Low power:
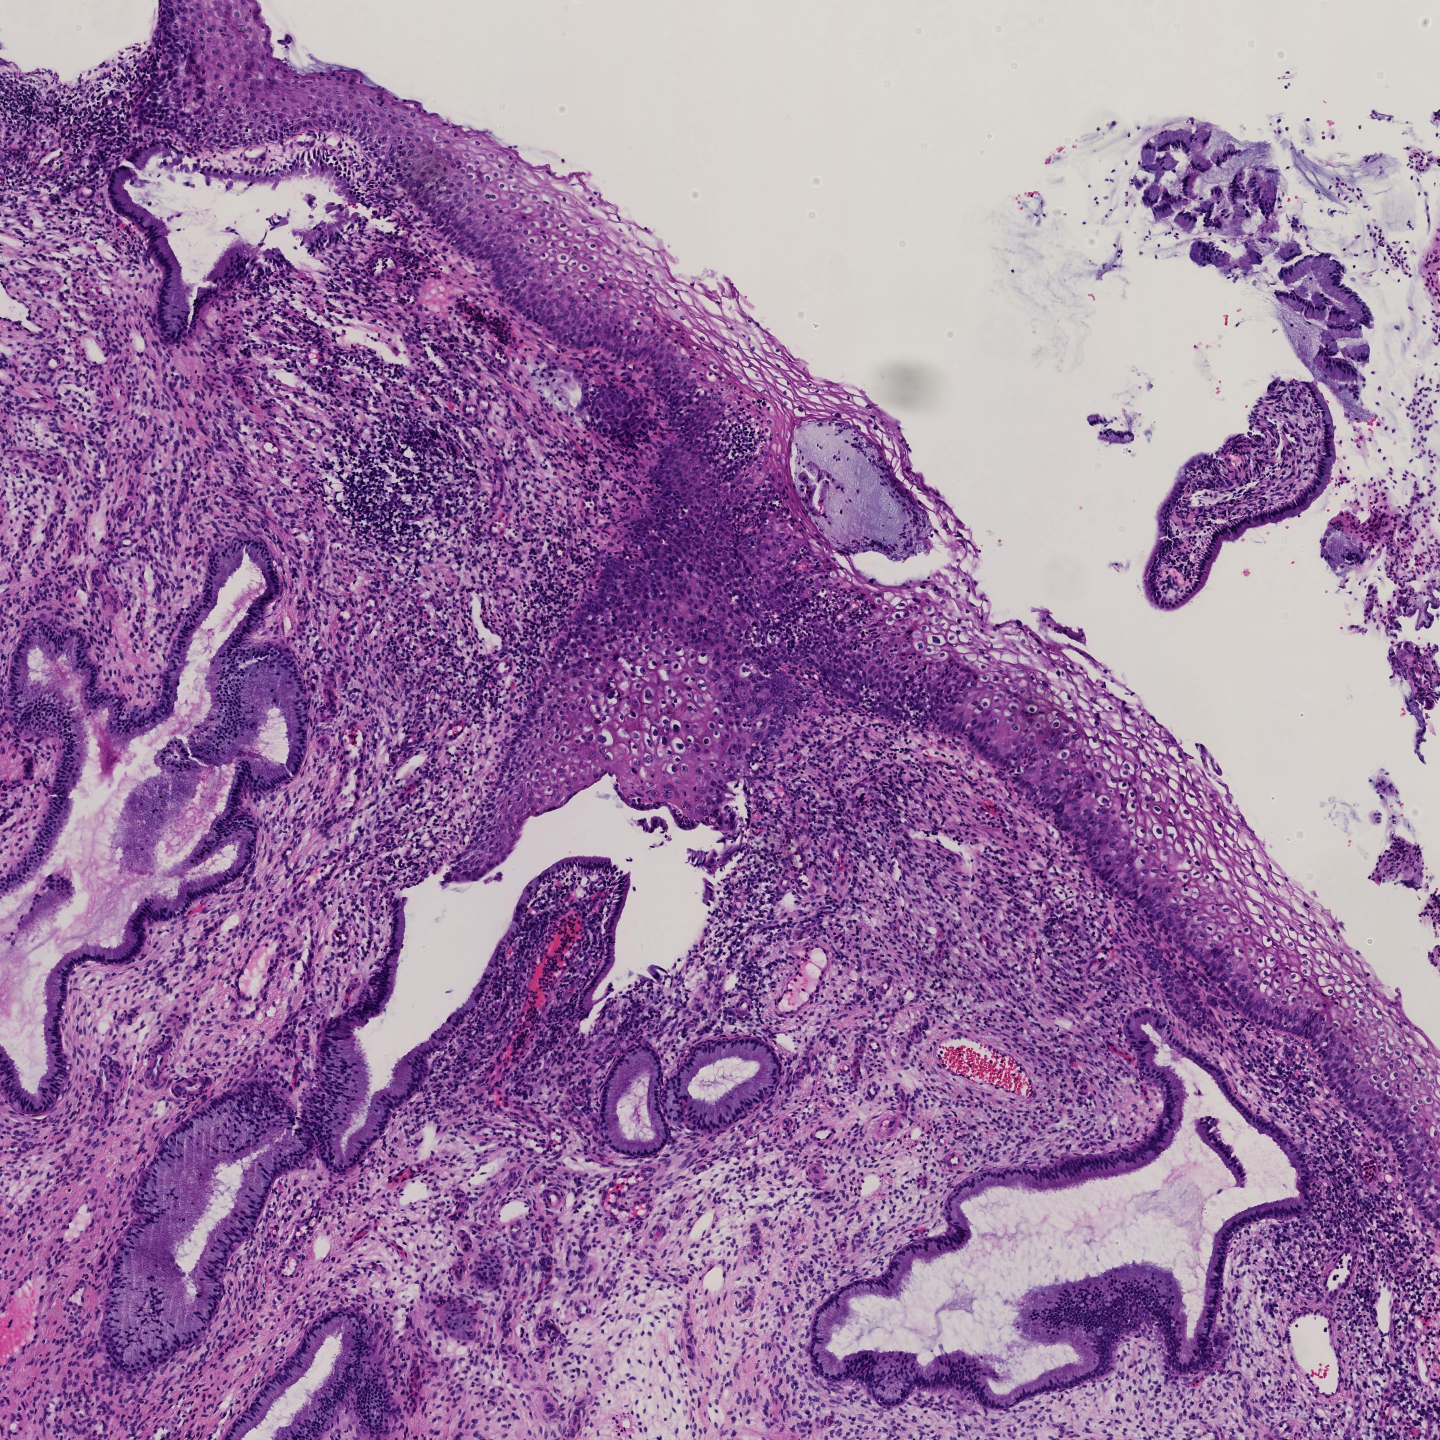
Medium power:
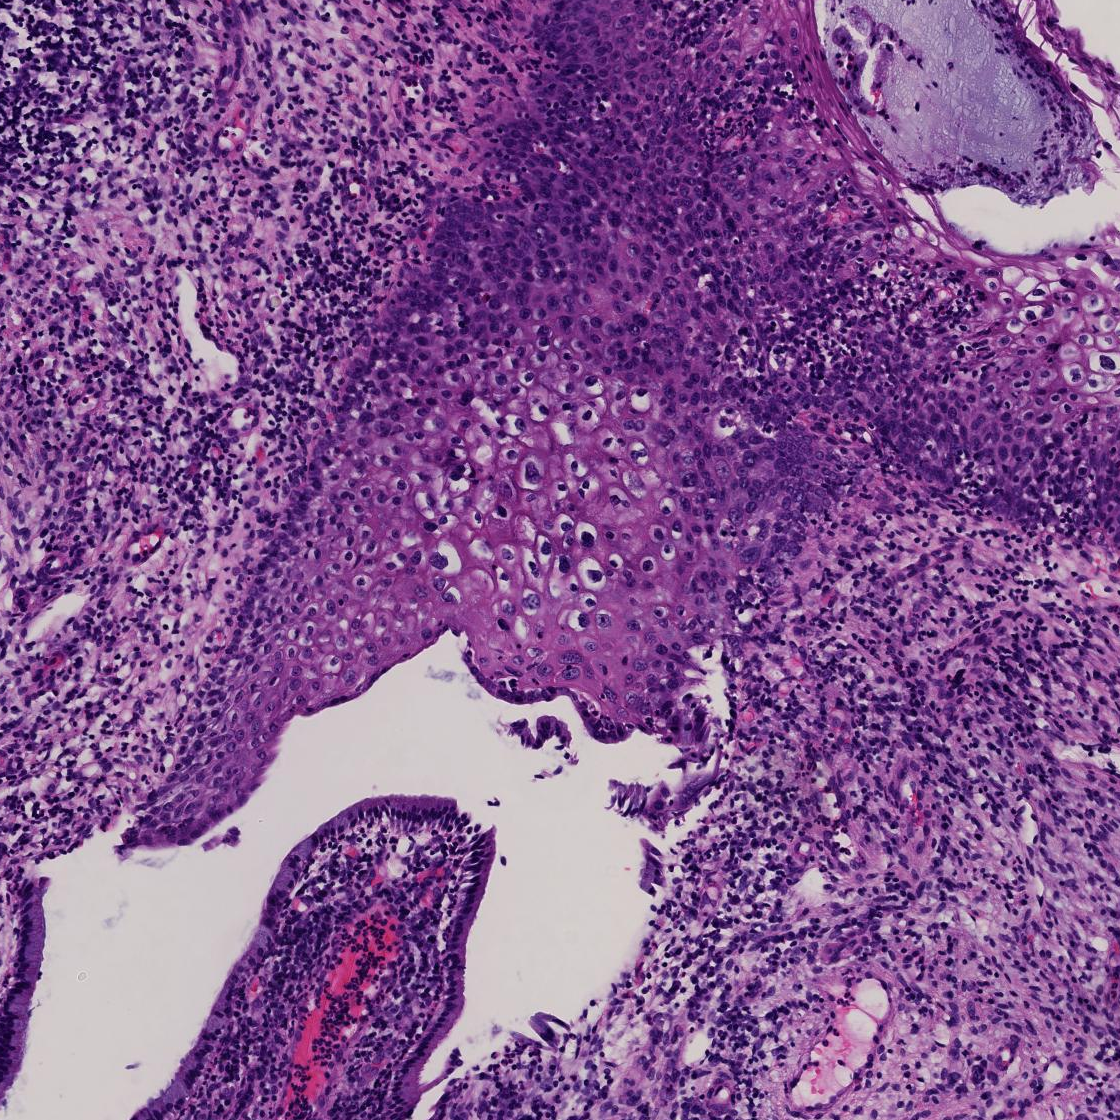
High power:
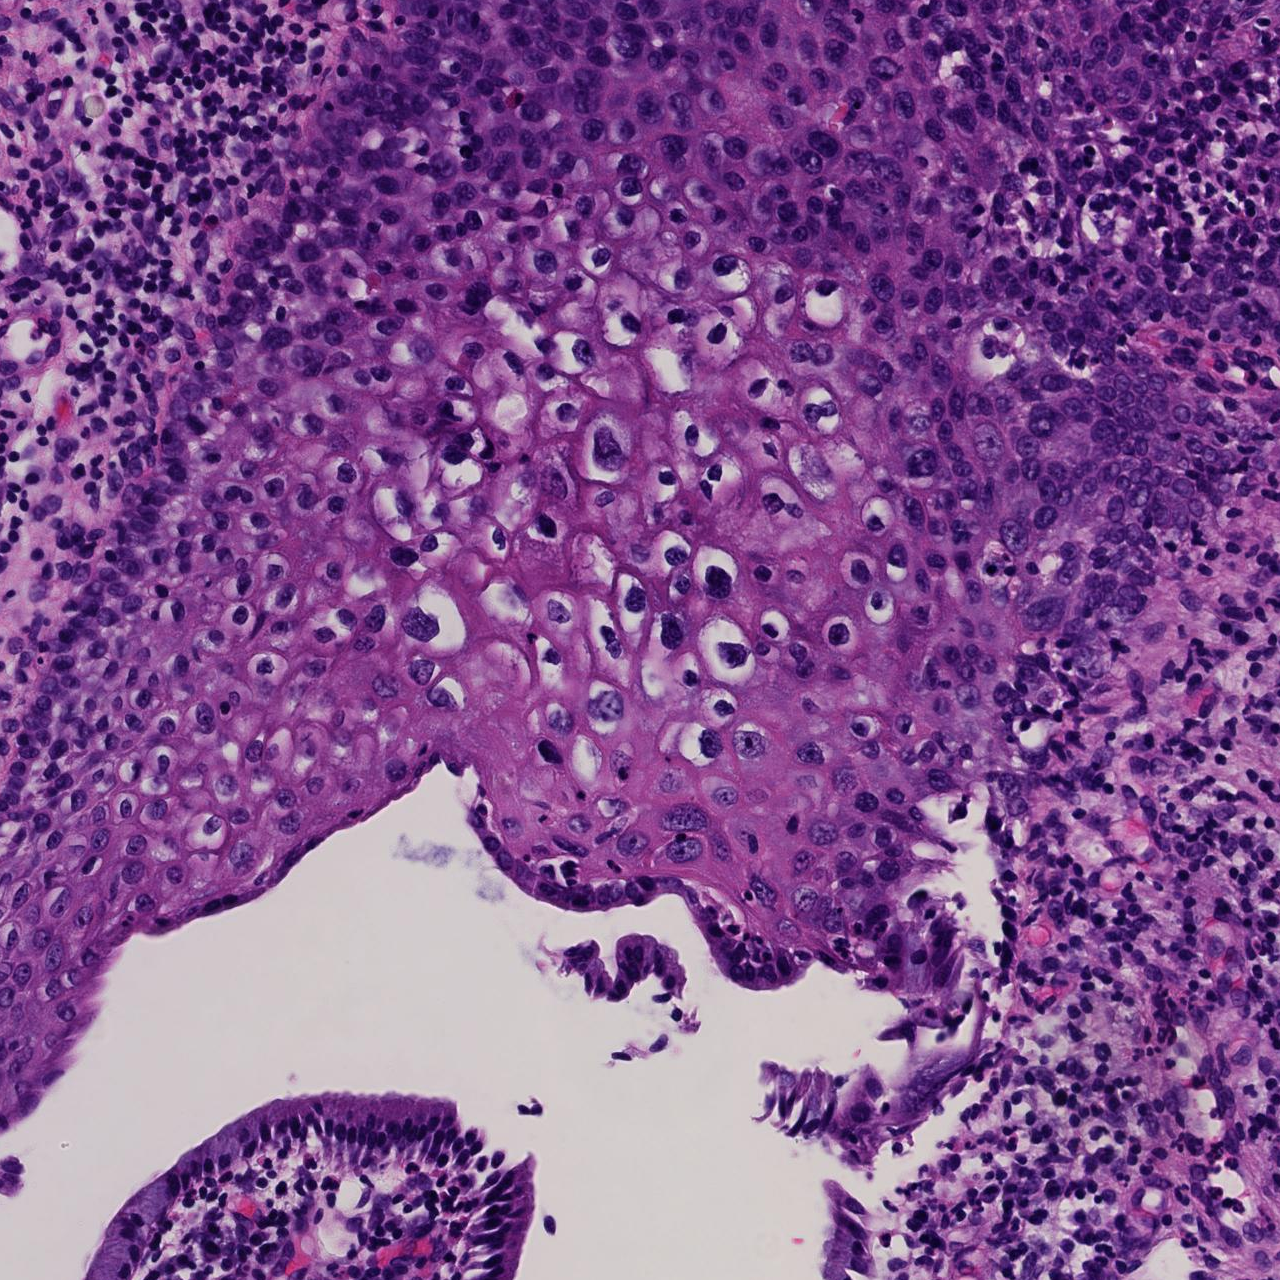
Biopsy of the uterine cervix.
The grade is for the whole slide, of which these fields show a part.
Slide grade: LSIL (low-grade squamous intraepithelial lesion).